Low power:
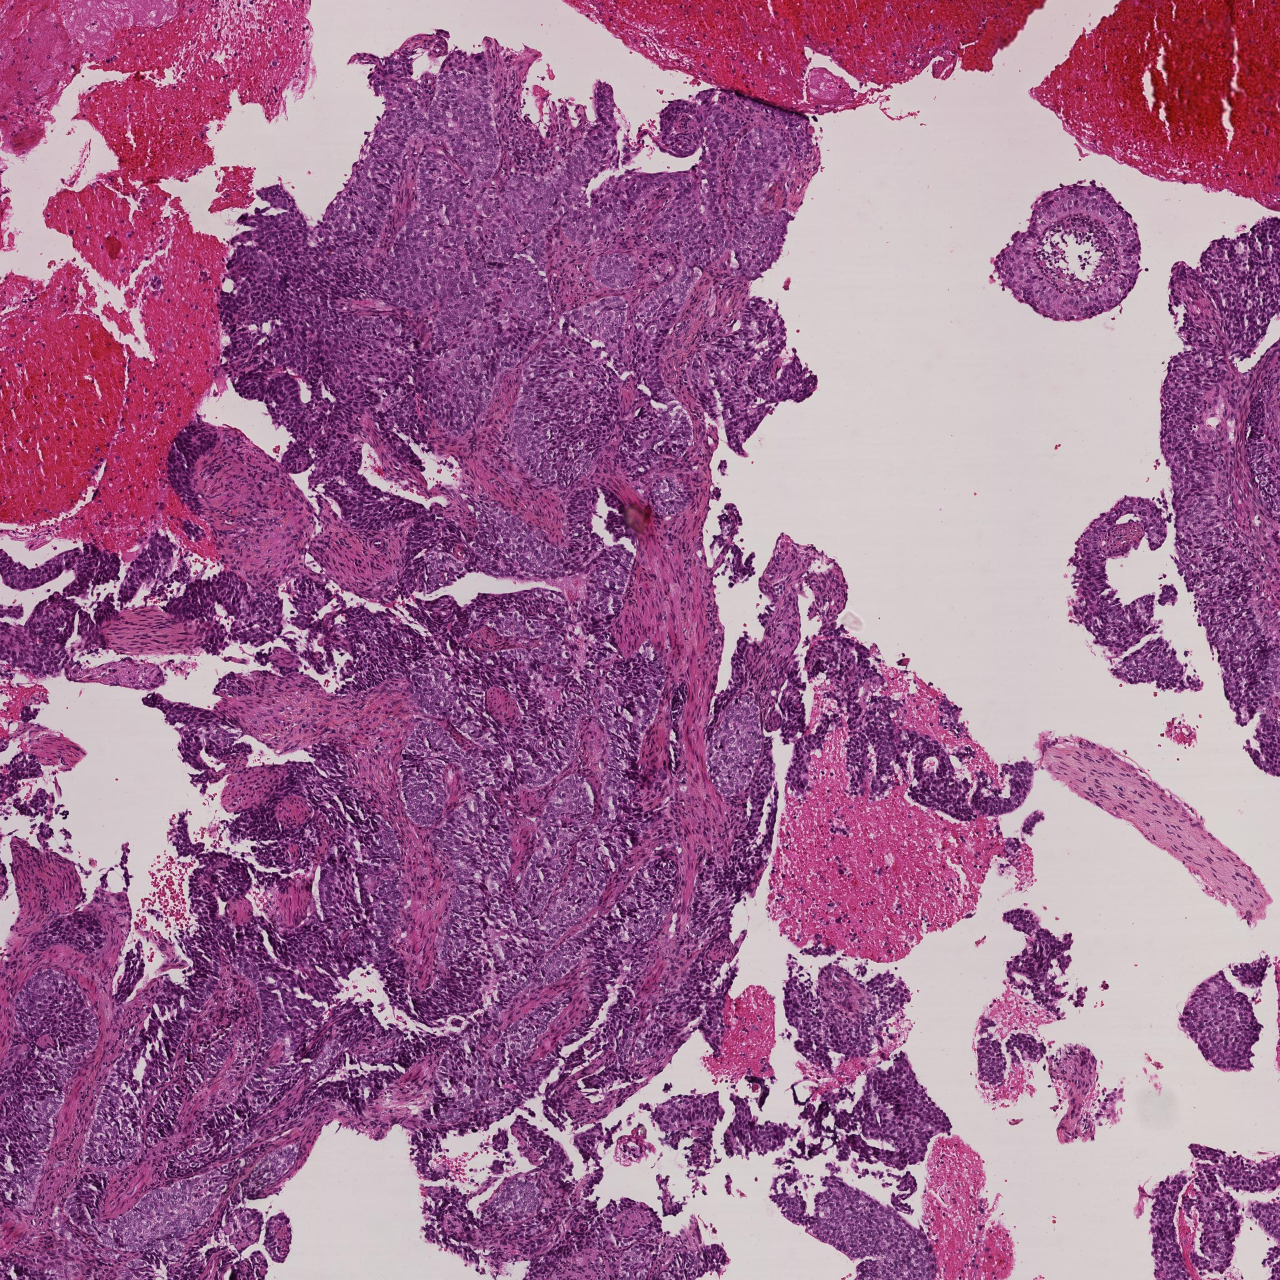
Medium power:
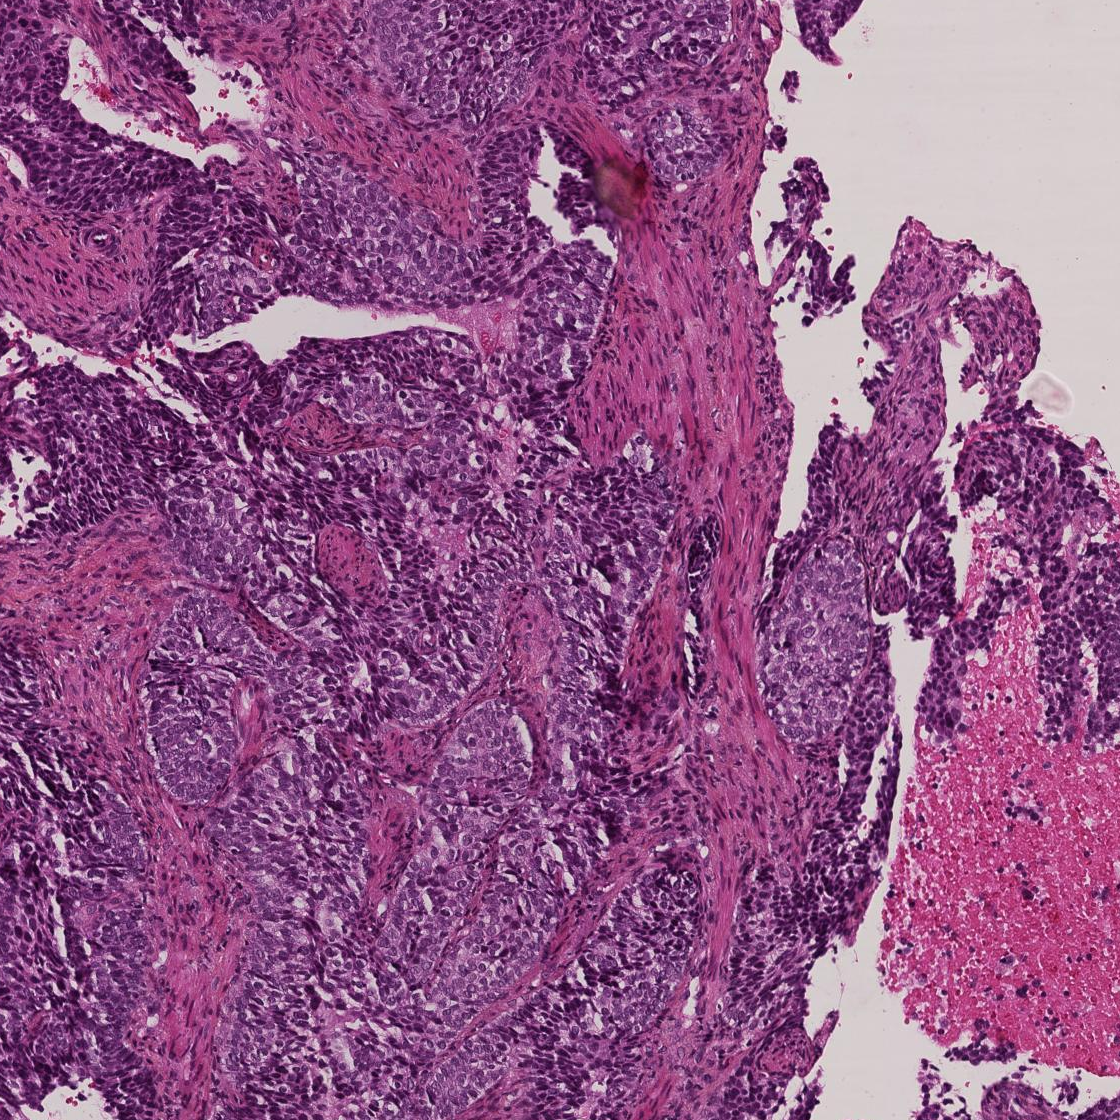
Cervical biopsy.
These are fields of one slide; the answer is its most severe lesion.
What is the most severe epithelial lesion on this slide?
Most severe finding on the slide: invasive cancer (squamous carcinoma).